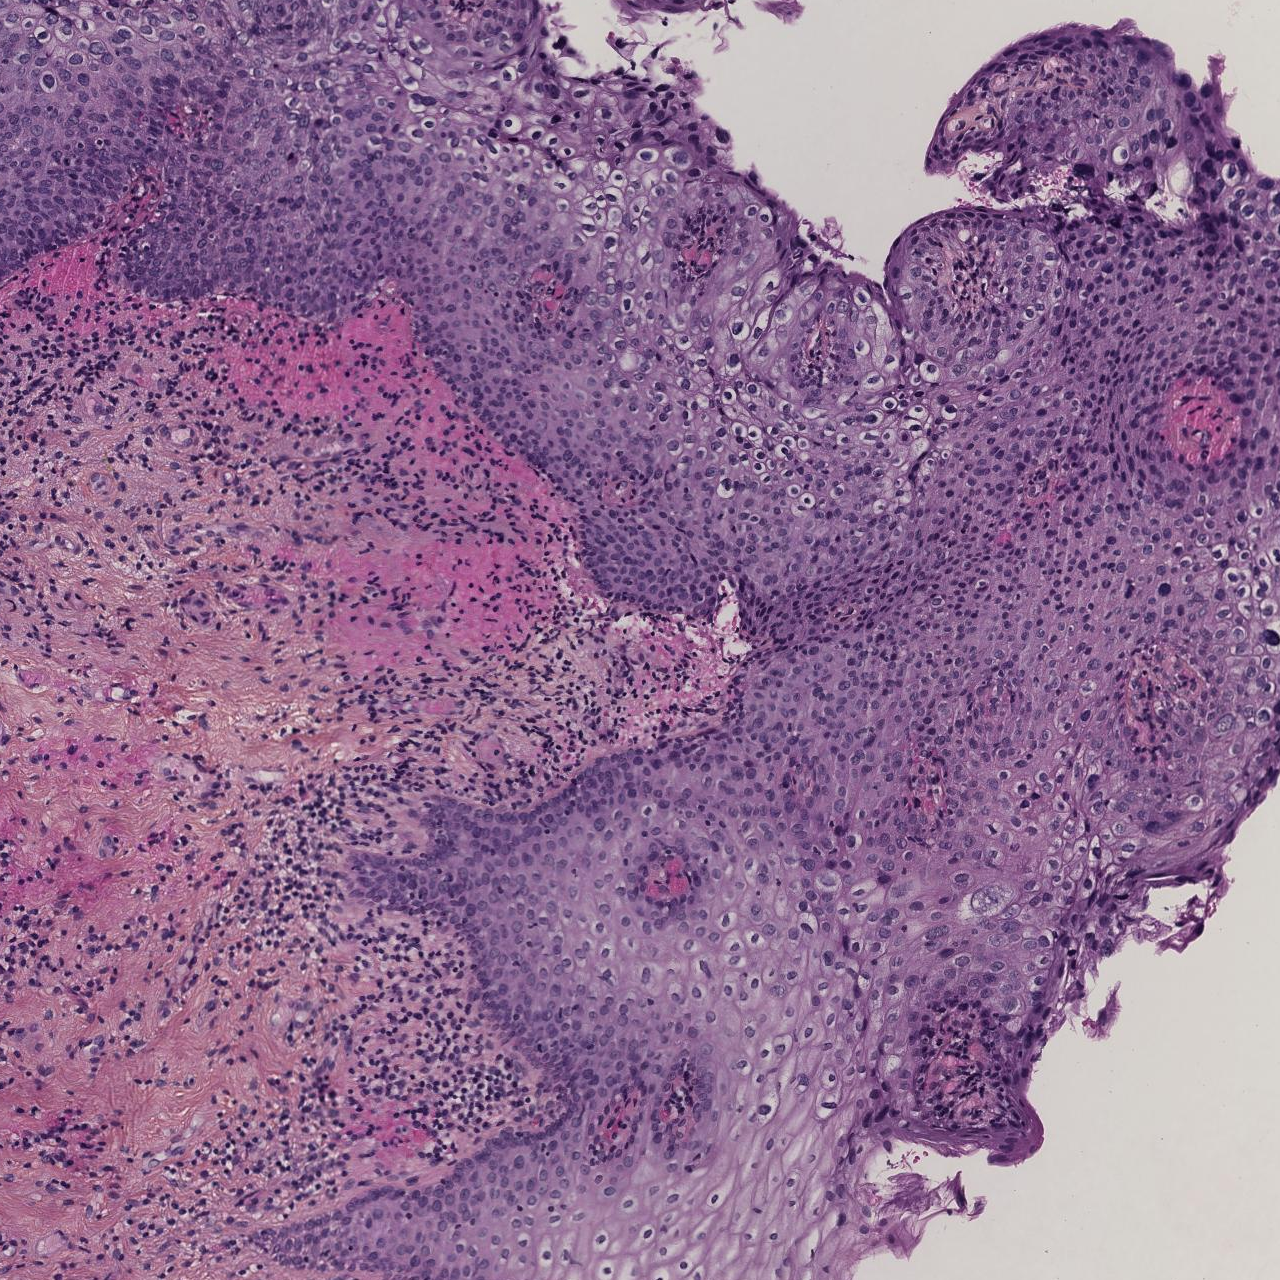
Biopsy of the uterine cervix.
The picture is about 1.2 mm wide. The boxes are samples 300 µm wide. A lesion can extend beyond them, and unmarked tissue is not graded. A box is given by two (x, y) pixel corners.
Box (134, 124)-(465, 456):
High-grade squamous intraepithelial lesion.
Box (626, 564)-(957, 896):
High-grade squamous intraepithelial lesion.